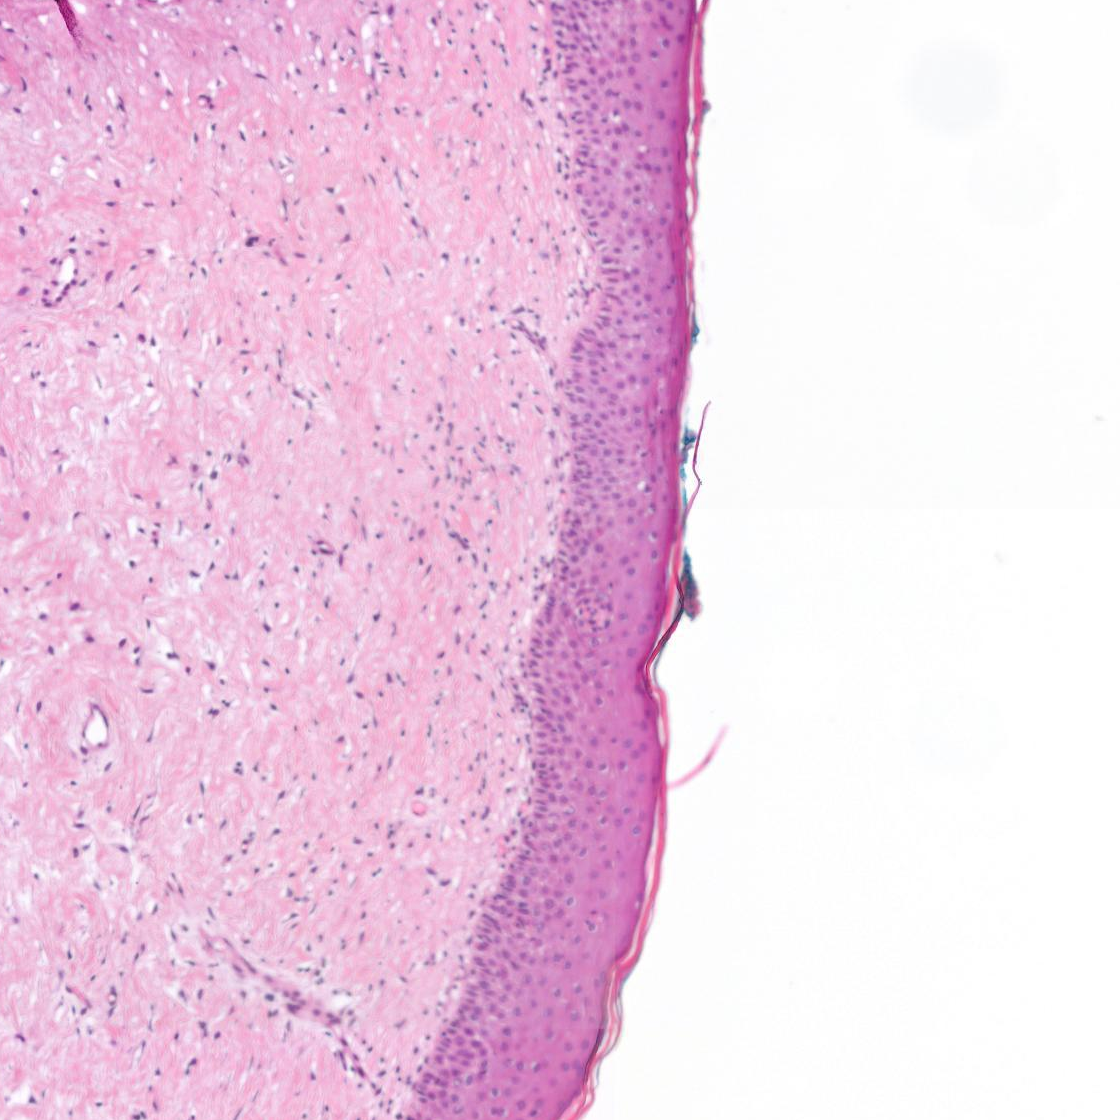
Biopsy of the uterine cervix.
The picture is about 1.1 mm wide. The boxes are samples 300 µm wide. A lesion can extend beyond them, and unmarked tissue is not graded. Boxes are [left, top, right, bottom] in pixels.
Benign: [503, 13, 812, 322]; [413, 589, 722, 898]